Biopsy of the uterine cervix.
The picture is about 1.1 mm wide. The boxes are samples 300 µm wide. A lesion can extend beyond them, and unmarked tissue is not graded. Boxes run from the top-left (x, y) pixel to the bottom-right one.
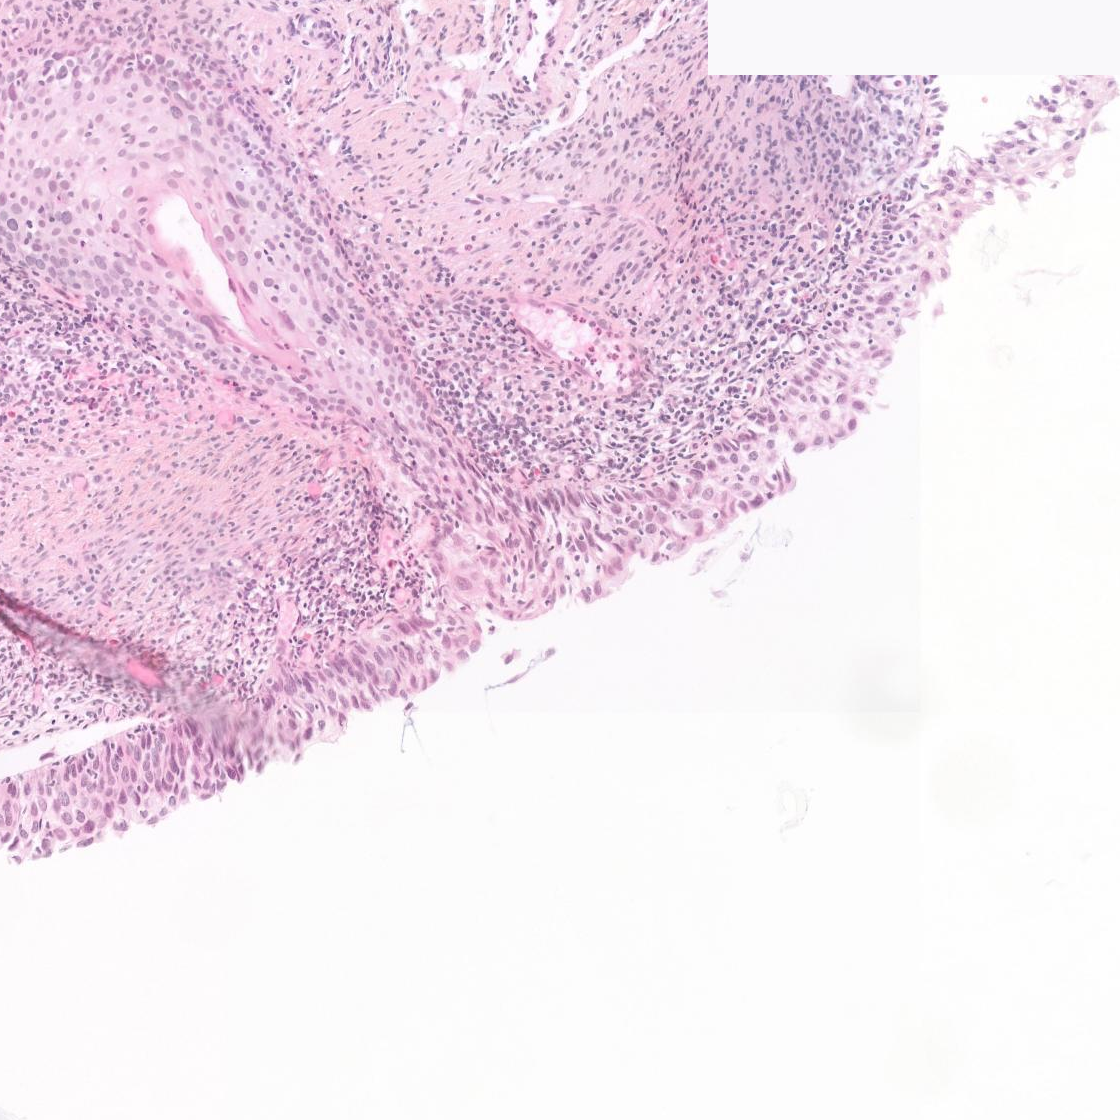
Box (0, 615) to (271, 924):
HSIL (high-grade squamous intraepithelial lesion).
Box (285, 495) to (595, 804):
HSIL (high-grade squamous intraepithelial lesion).
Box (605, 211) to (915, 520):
HSIL (high-grade squamous intraepithelial lesion).